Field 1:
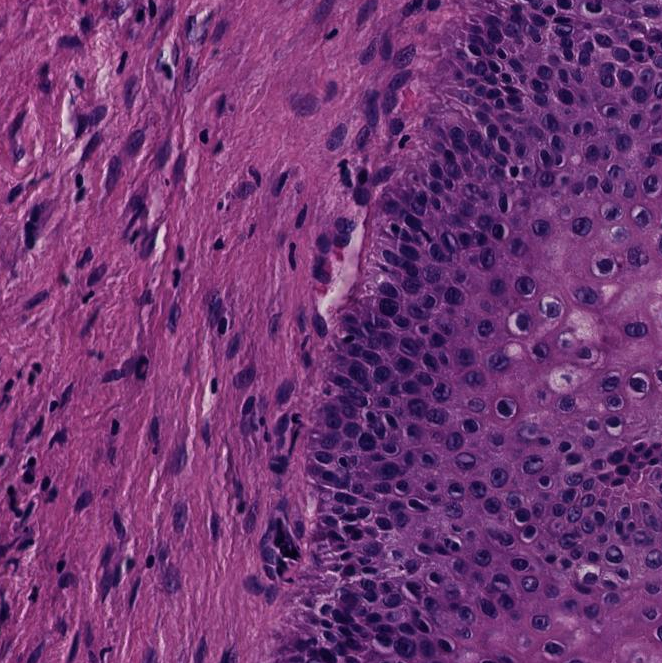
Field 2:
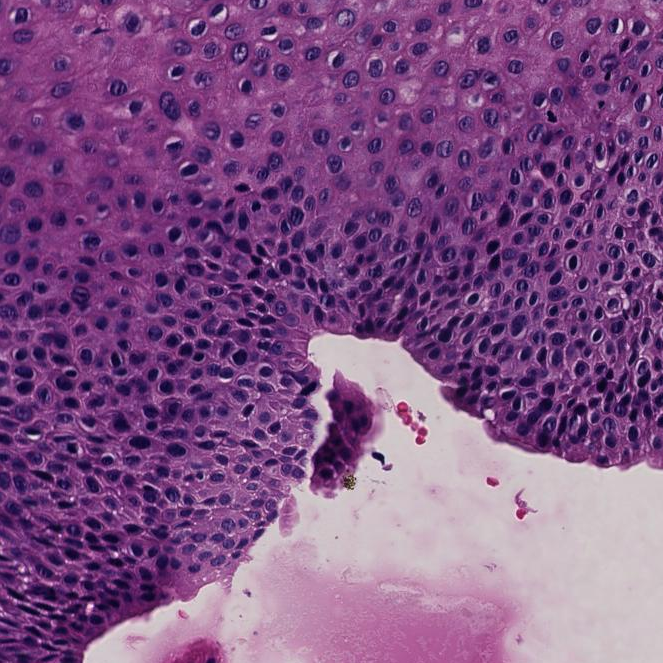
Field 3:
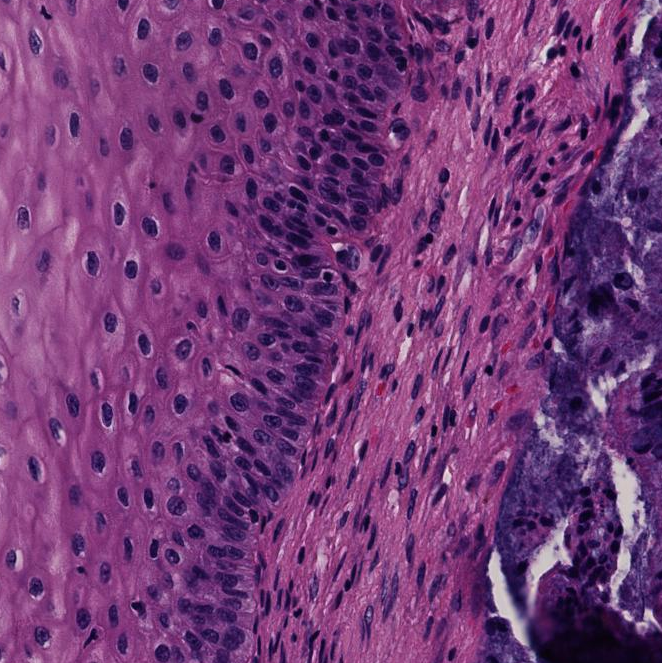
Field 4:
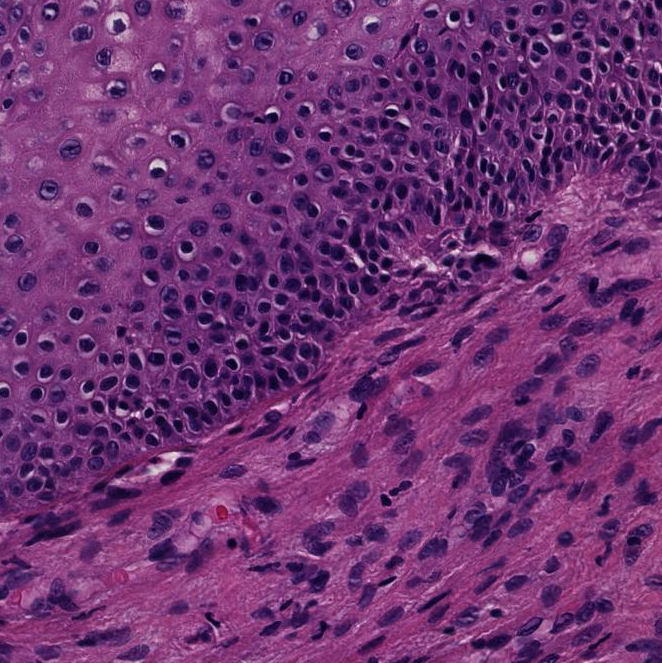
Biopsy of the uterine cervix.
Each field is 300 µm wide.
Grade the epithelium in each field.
Field 1: low-grade squamous intraepithelial lesion.
Field 2: low-grade squamous intraepithelial lesion.
Field 3: benign (normal or subnormal).
Field 4: low-grade squamous intraepithelial lesion.